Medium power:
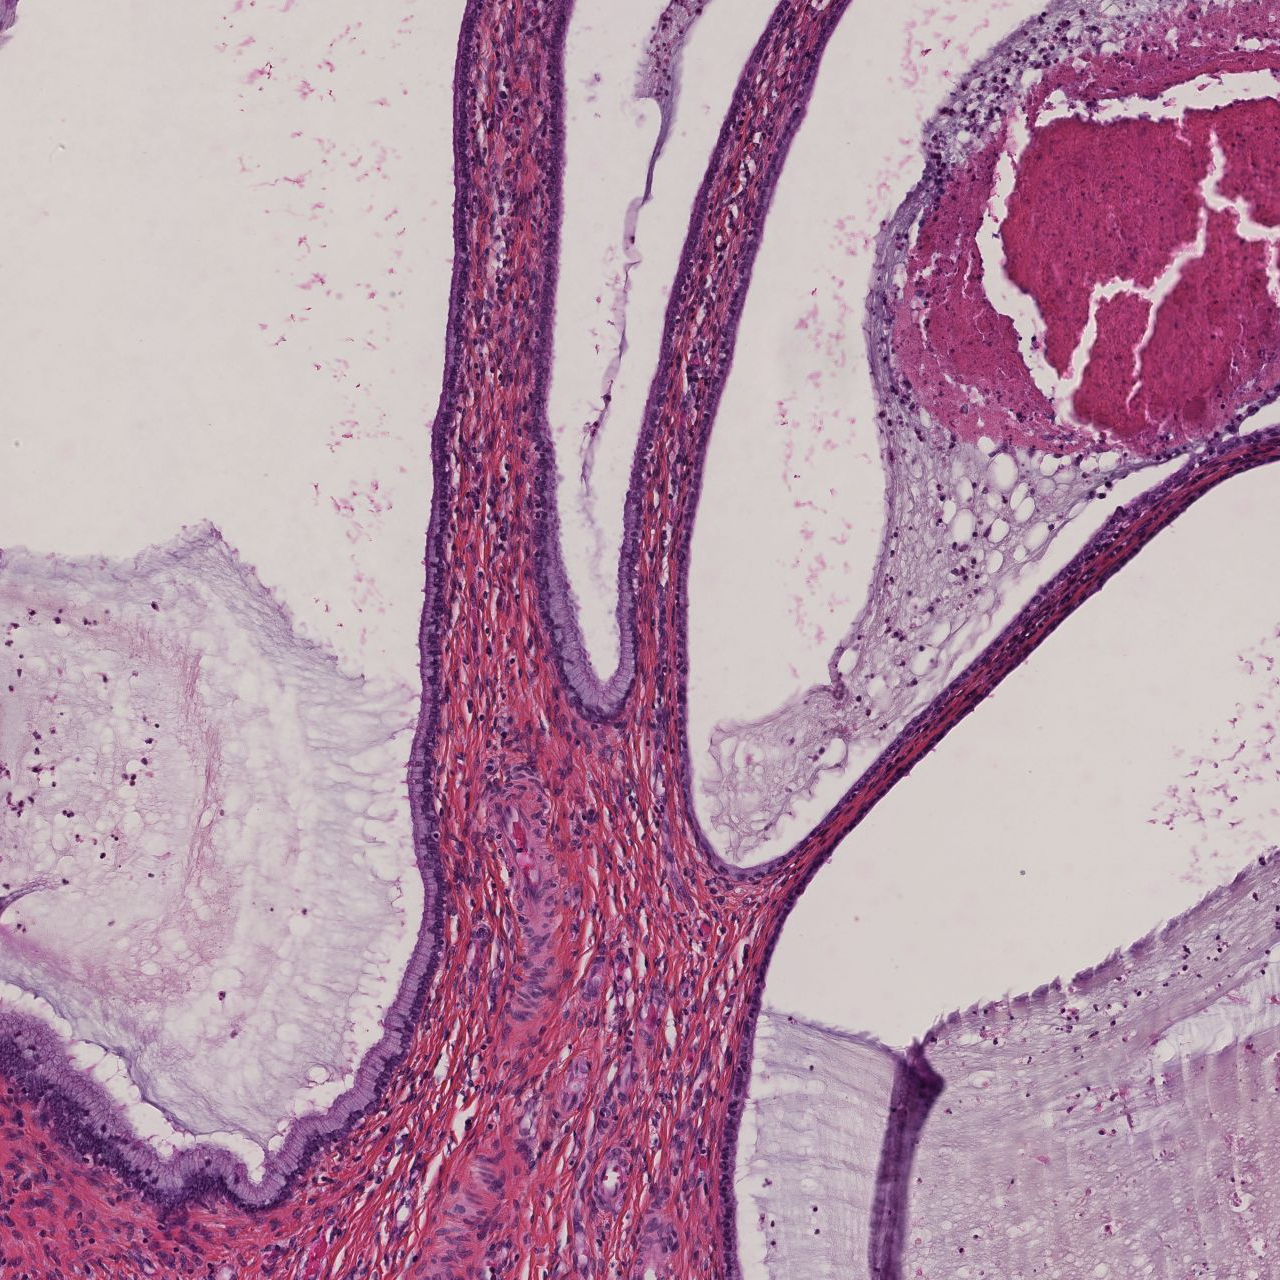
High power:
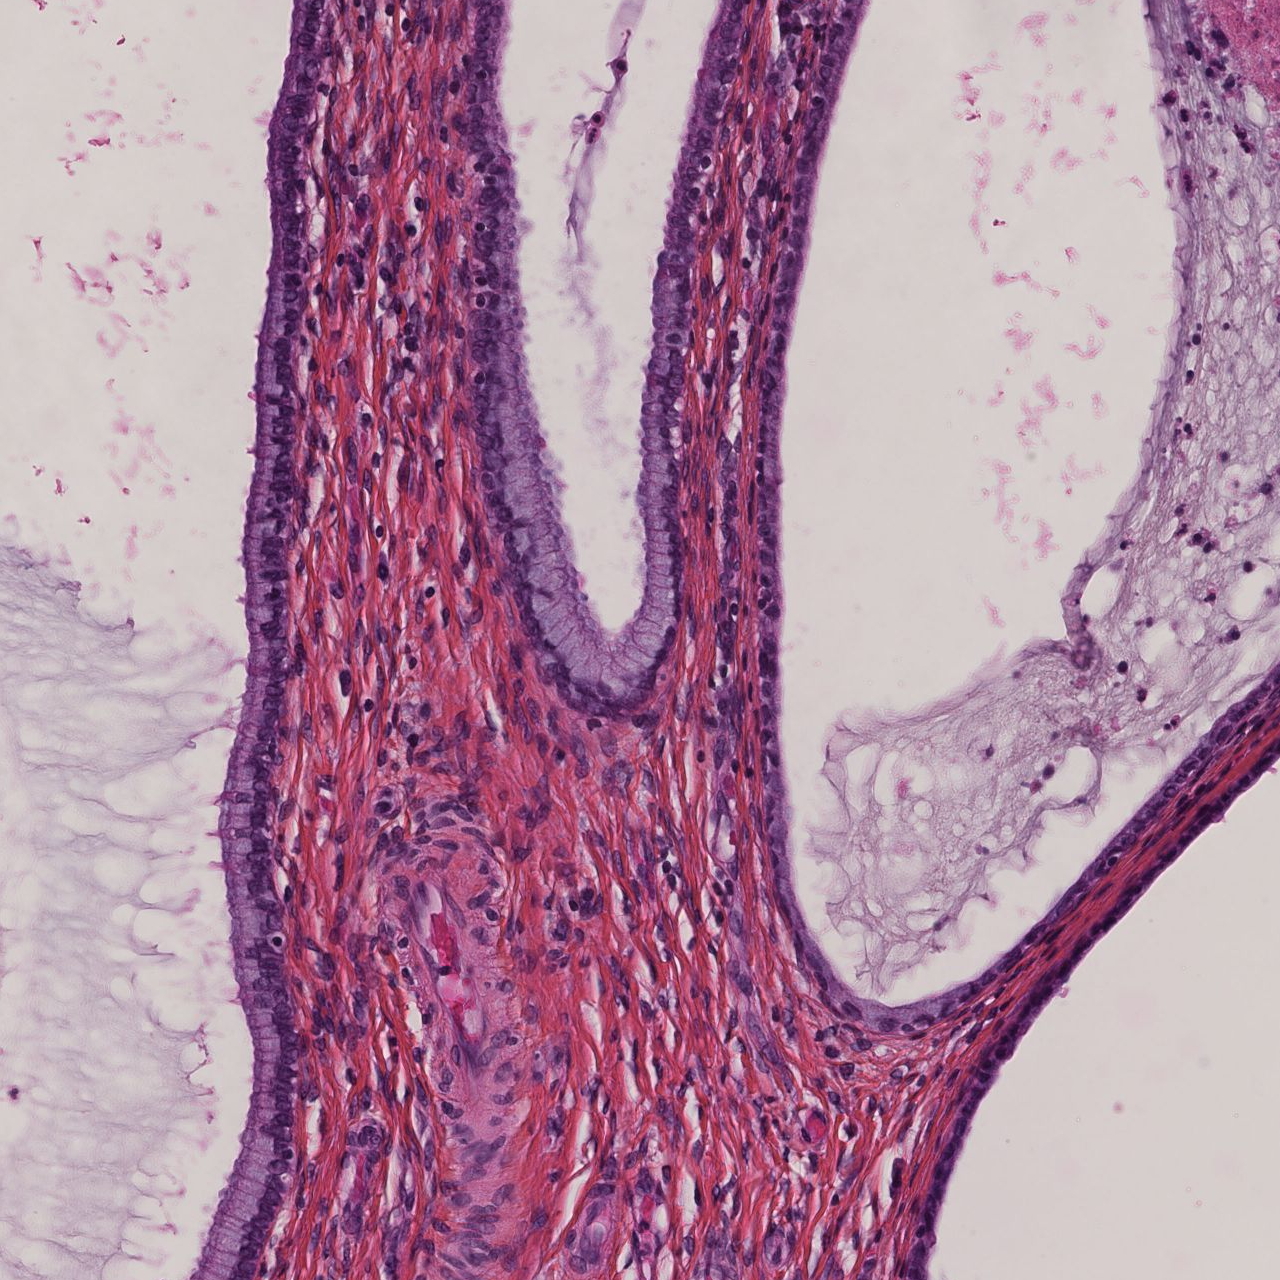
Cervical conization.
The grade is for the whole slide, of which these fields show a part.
Benign.